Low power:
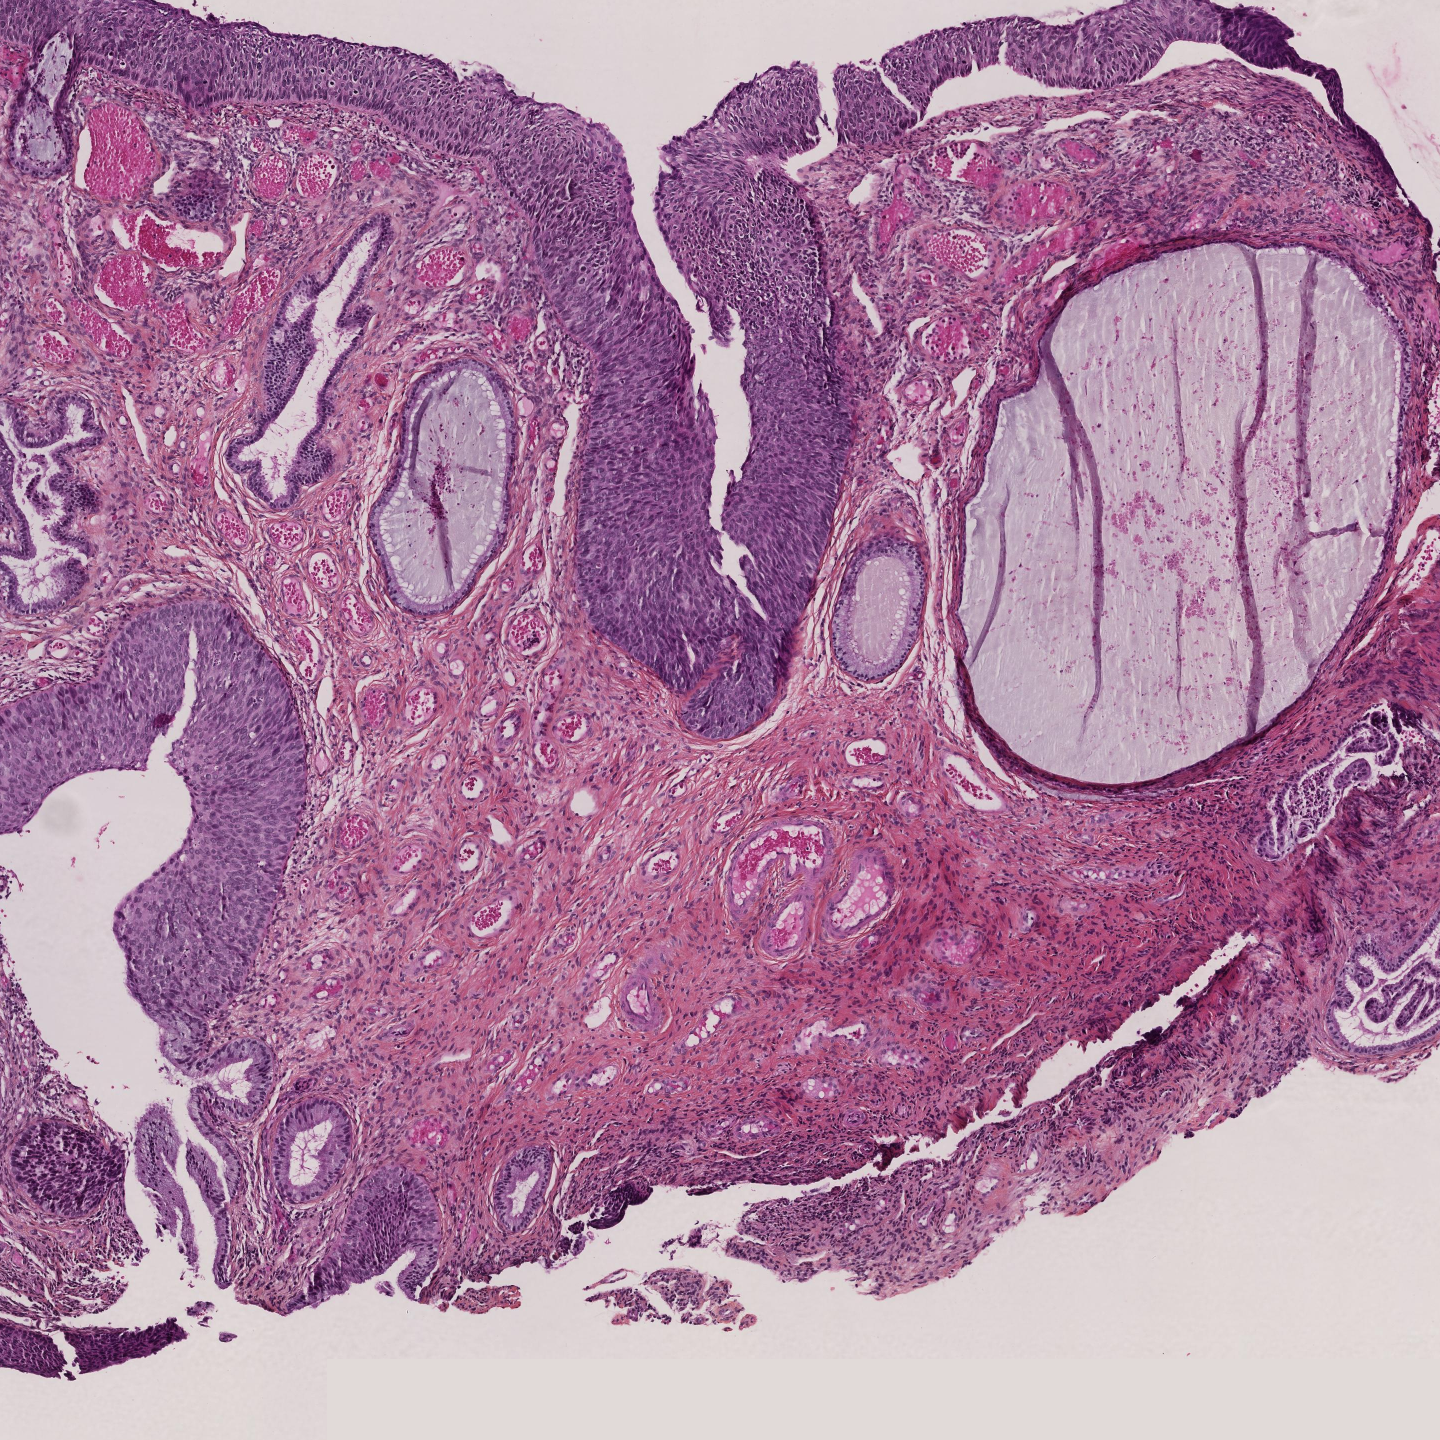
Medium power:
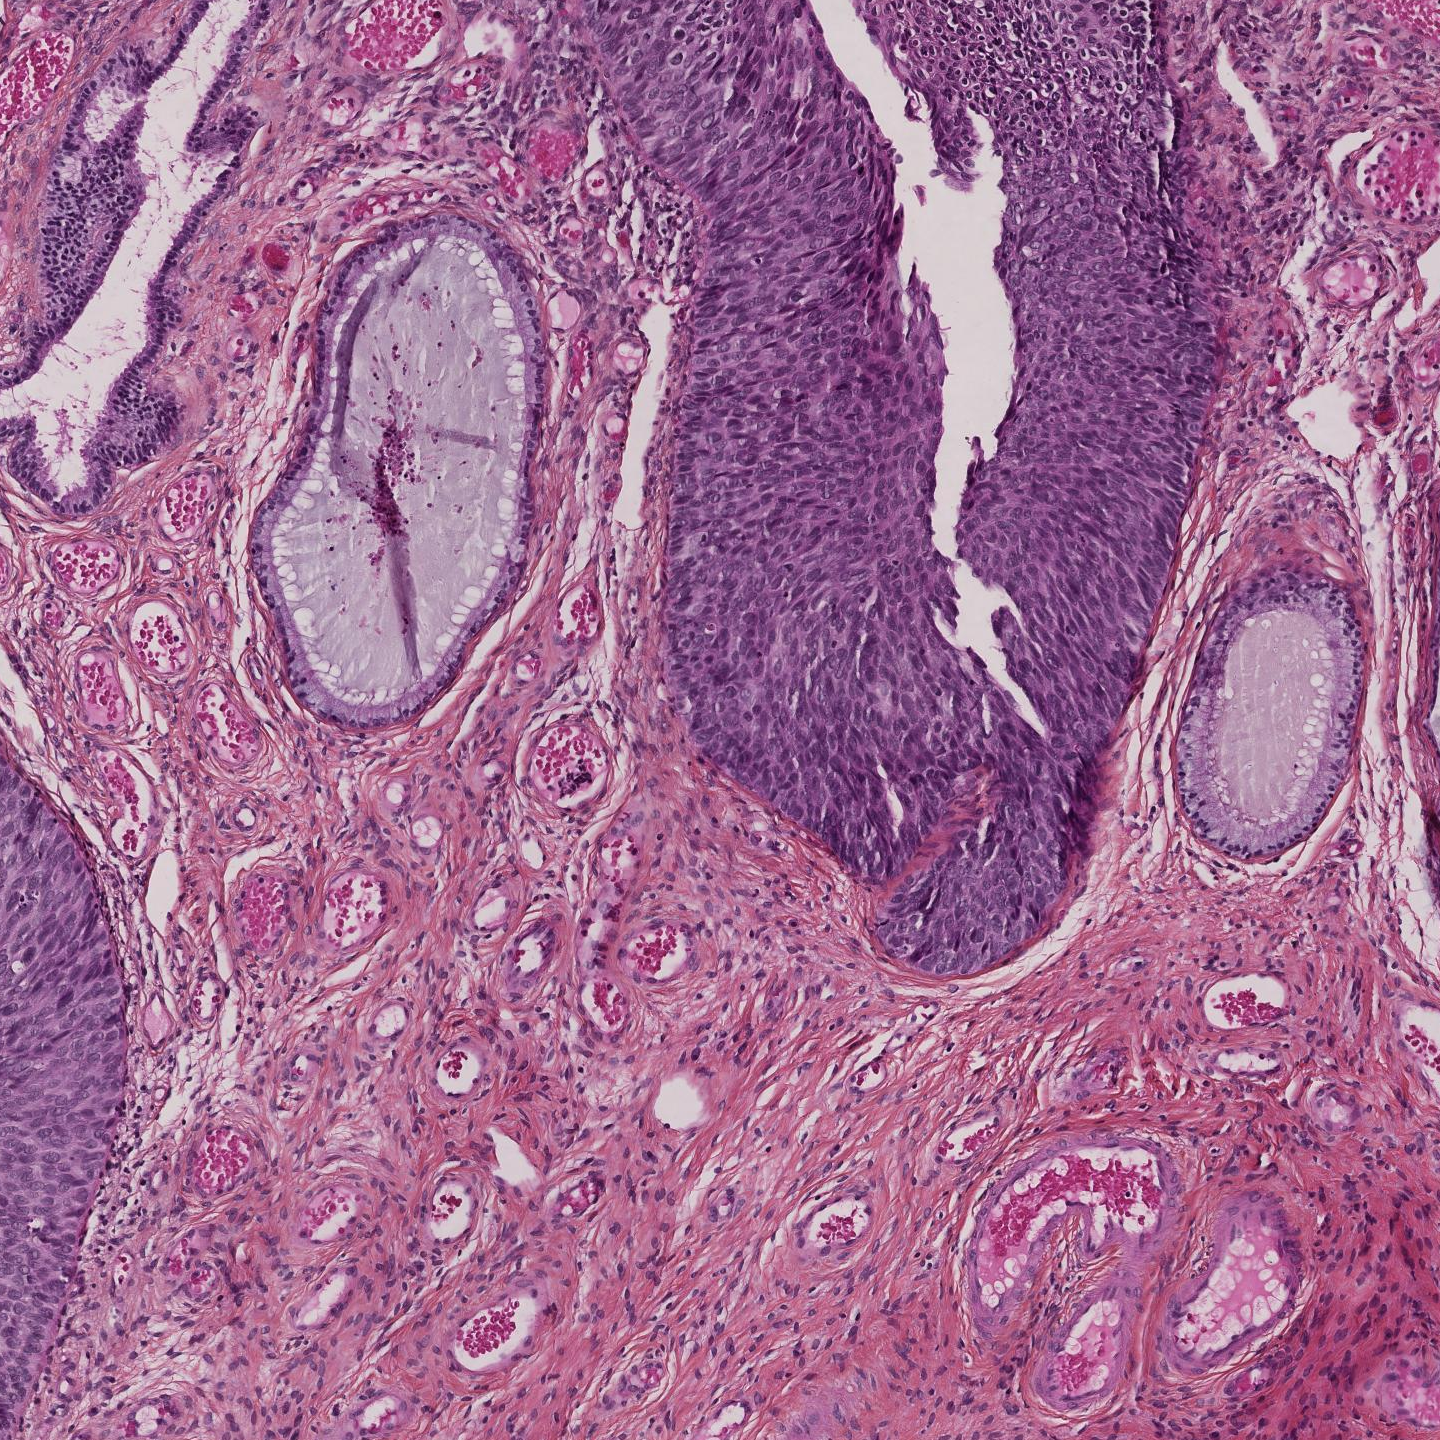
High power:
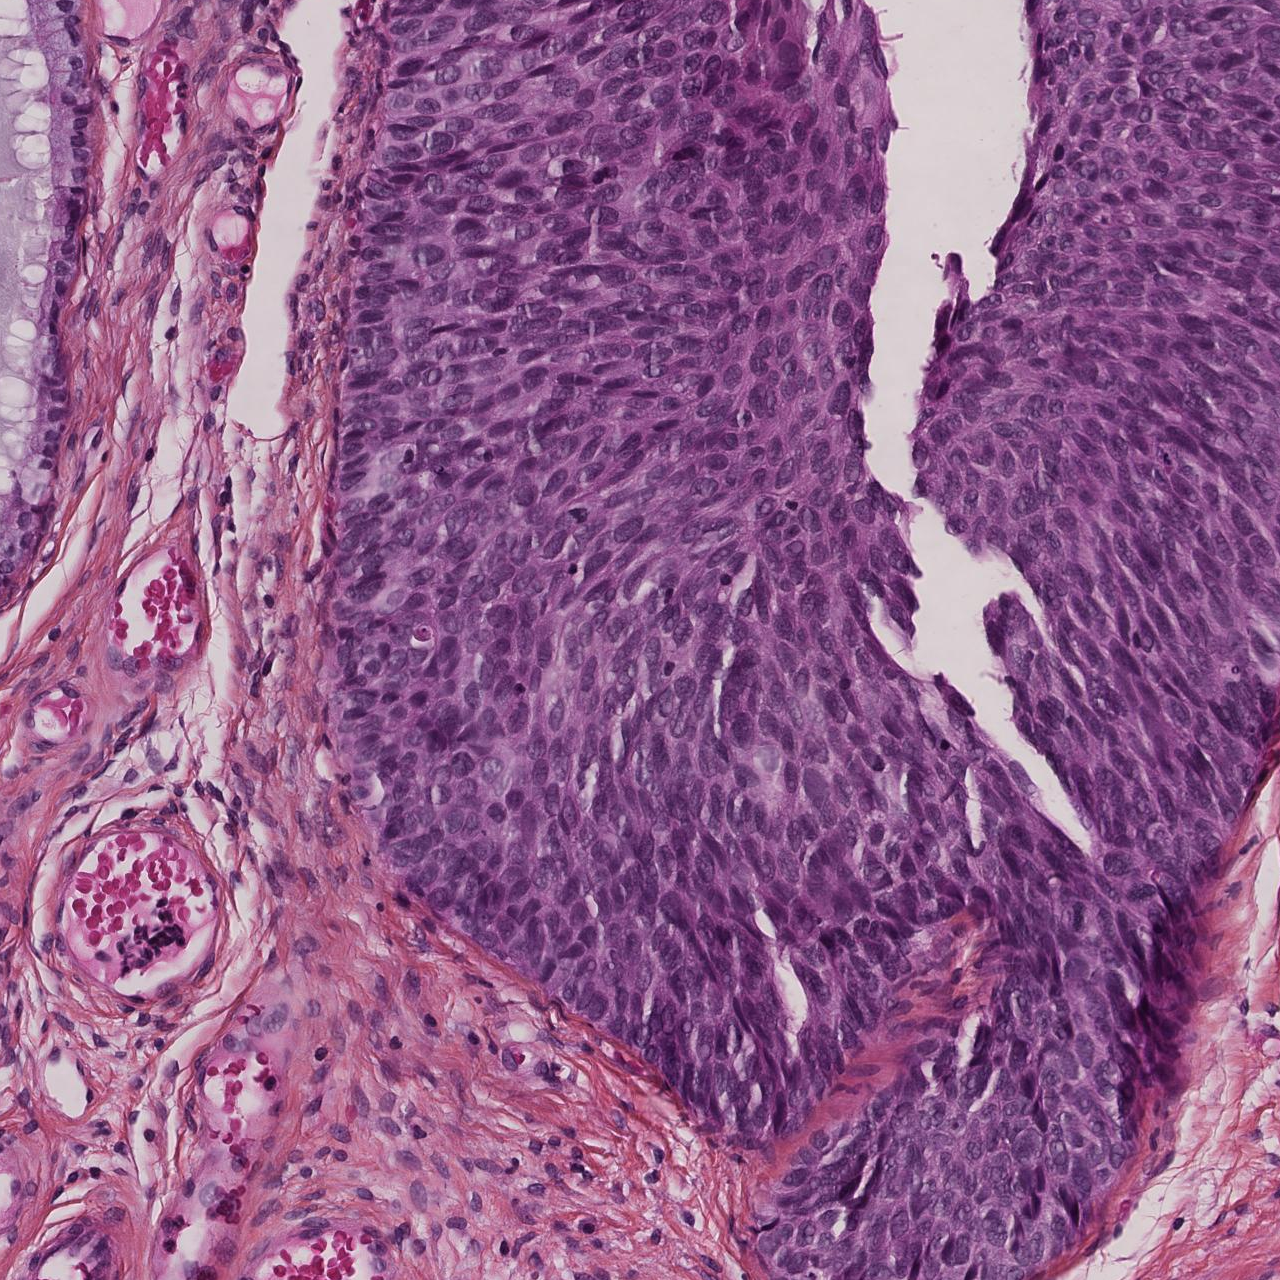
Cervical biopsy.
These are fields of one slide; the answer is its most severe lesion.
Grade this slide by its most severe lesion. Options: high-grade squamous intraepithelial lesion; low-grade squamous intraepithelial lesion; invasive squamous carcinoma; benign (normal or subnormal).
High-grade squamous intraepithelial lesion.